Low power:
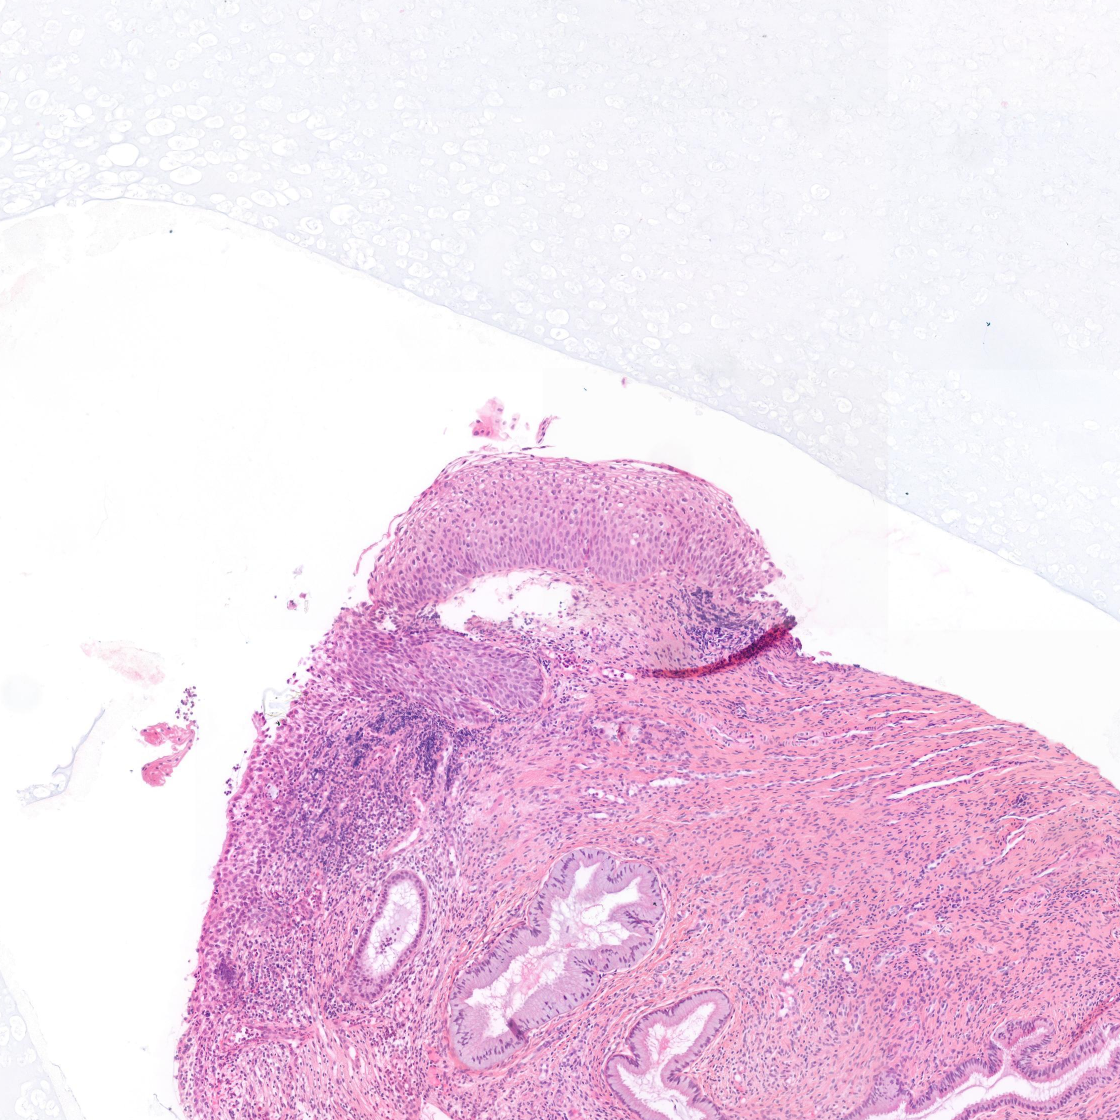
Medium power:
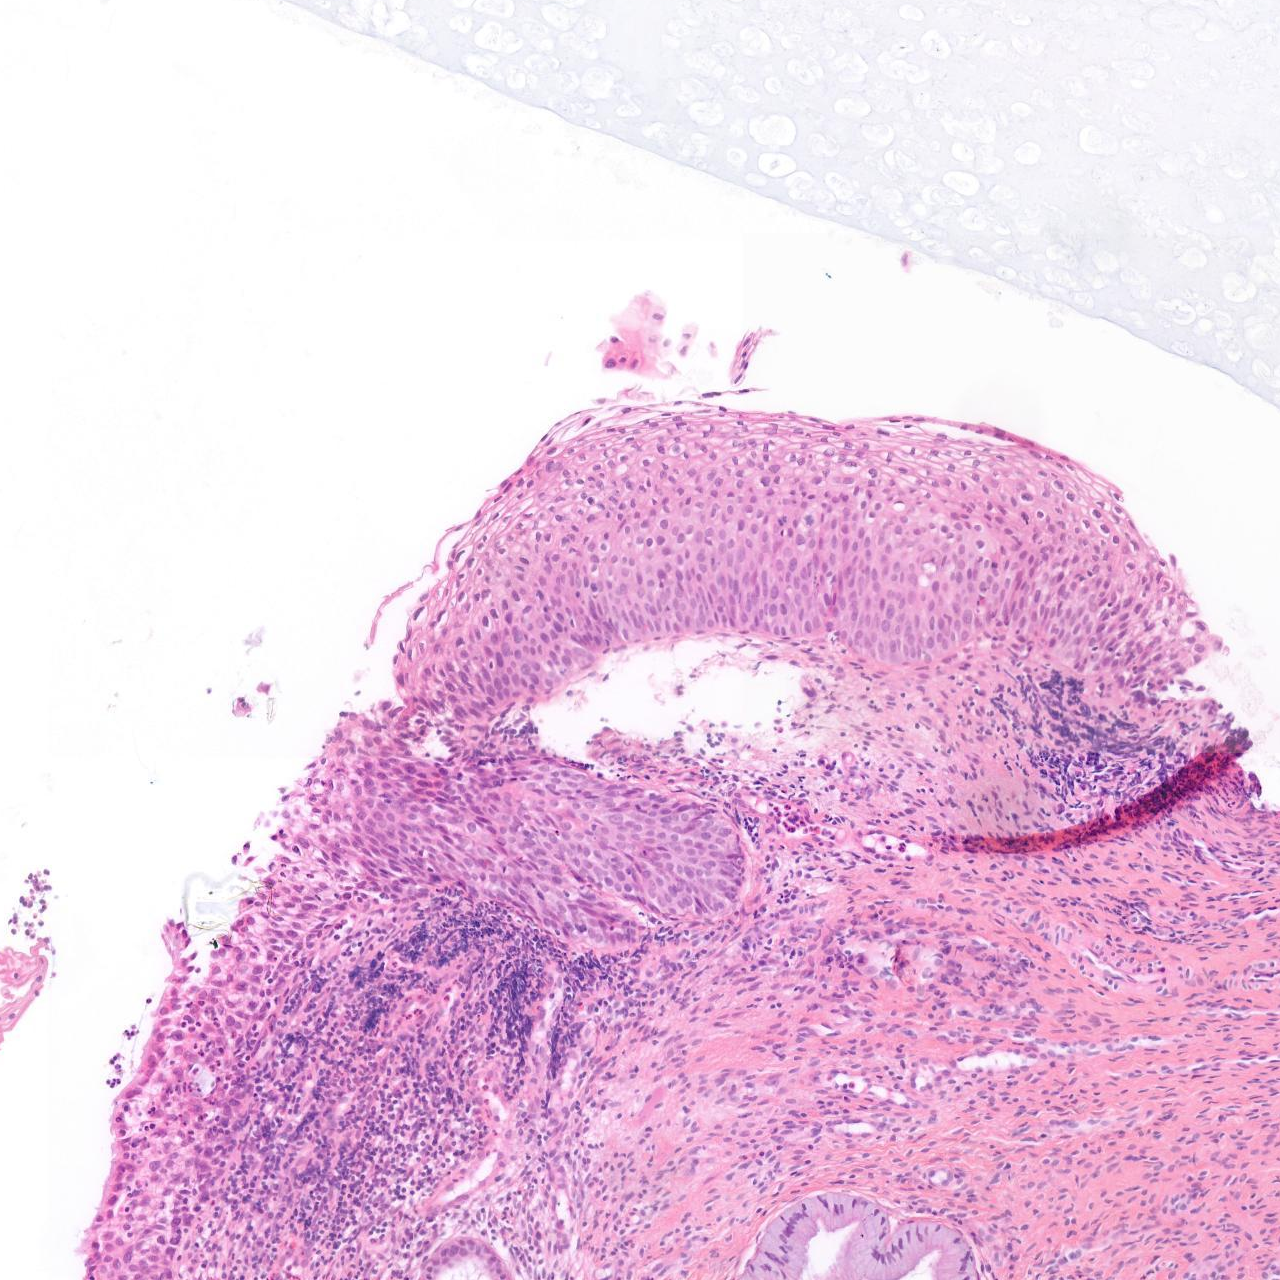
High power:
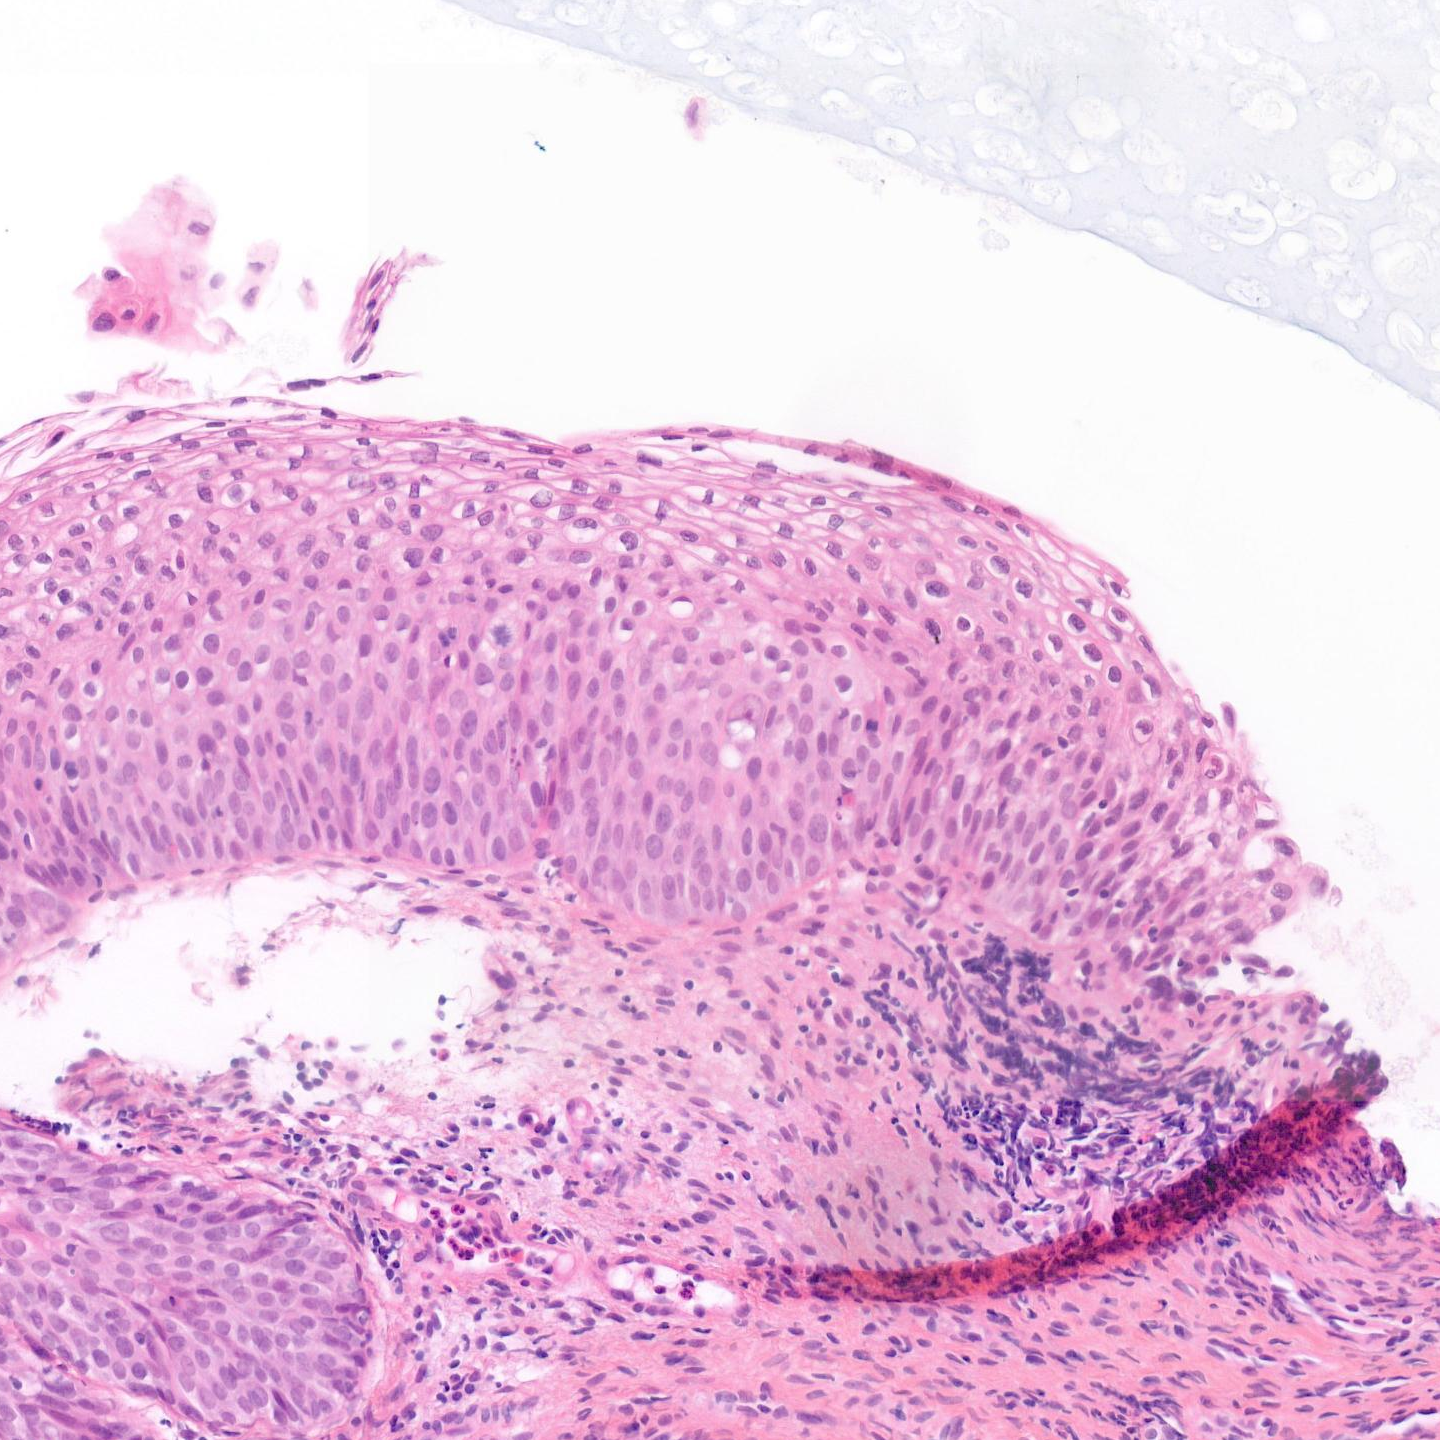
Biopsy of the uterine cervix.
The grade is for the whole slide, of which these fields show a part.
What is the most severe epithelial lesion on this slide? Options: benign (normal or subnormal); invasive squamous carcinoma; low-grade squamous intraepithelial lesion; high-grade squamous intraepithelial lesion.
High-grade squamous intraepithelial lesion.